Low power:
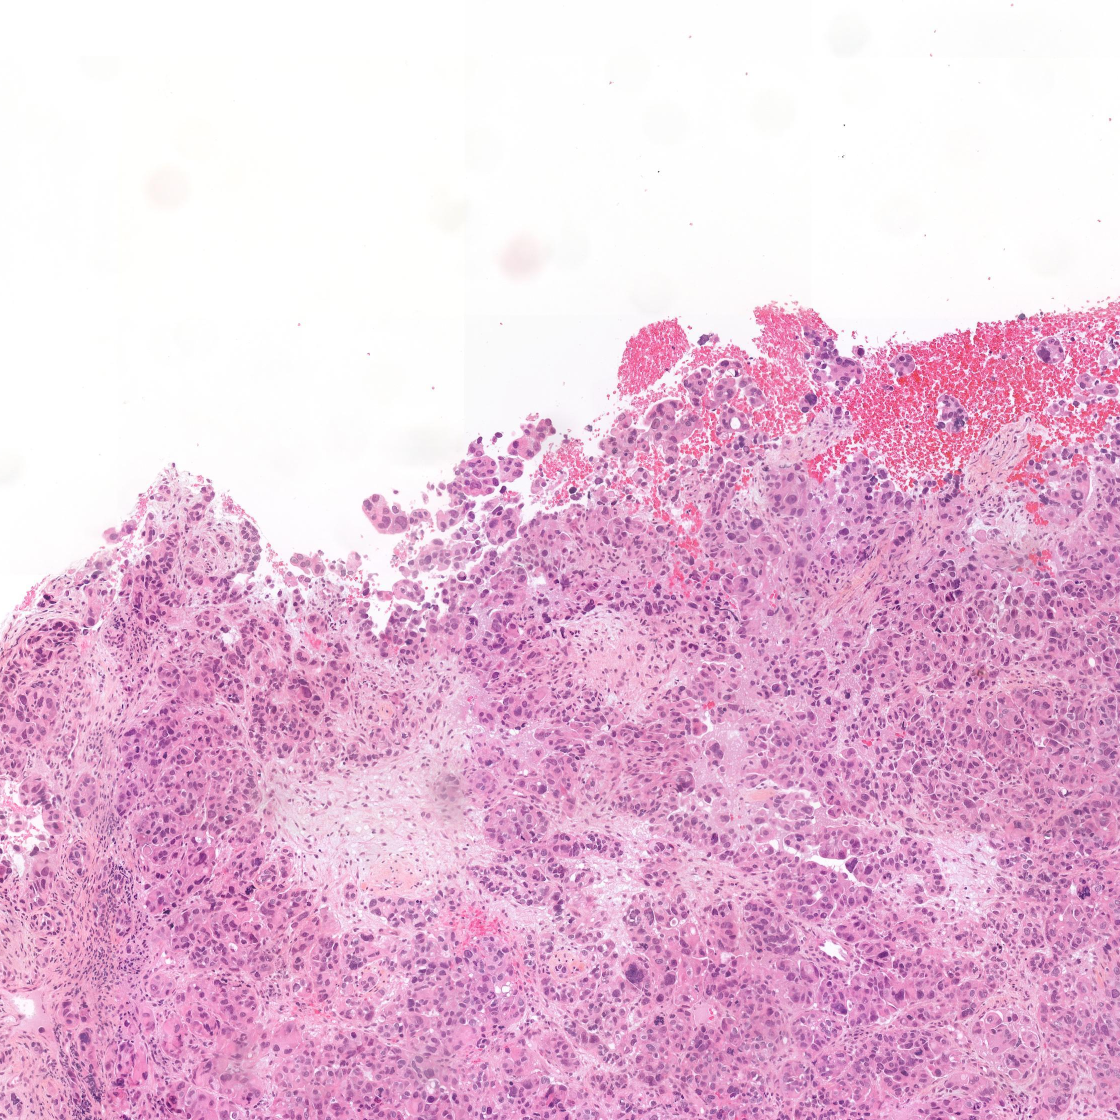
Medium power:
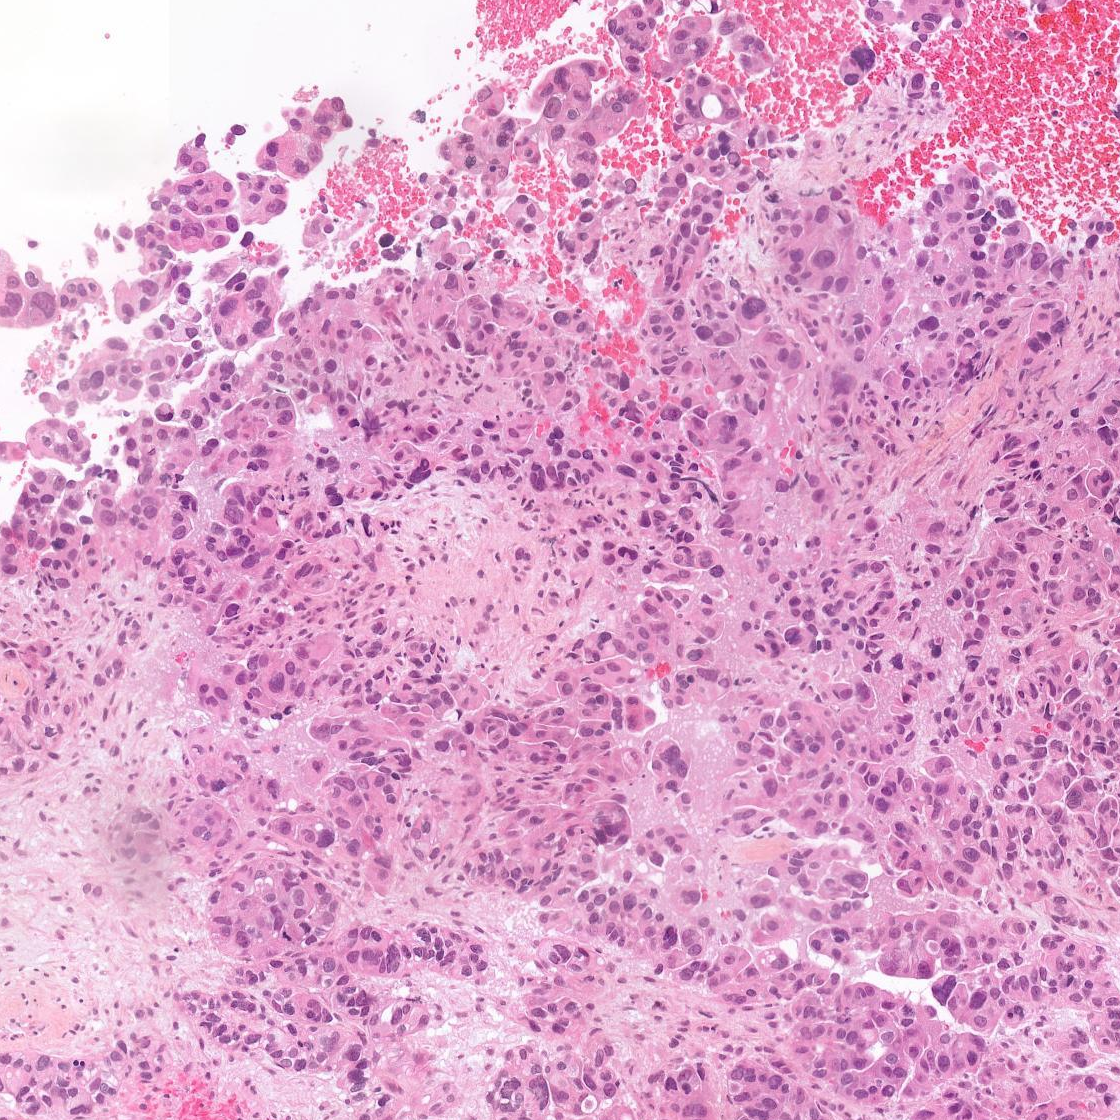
Cervical biopsy.
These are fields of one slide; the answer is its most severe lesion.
Slide grade: invasive squamous carcinoma.